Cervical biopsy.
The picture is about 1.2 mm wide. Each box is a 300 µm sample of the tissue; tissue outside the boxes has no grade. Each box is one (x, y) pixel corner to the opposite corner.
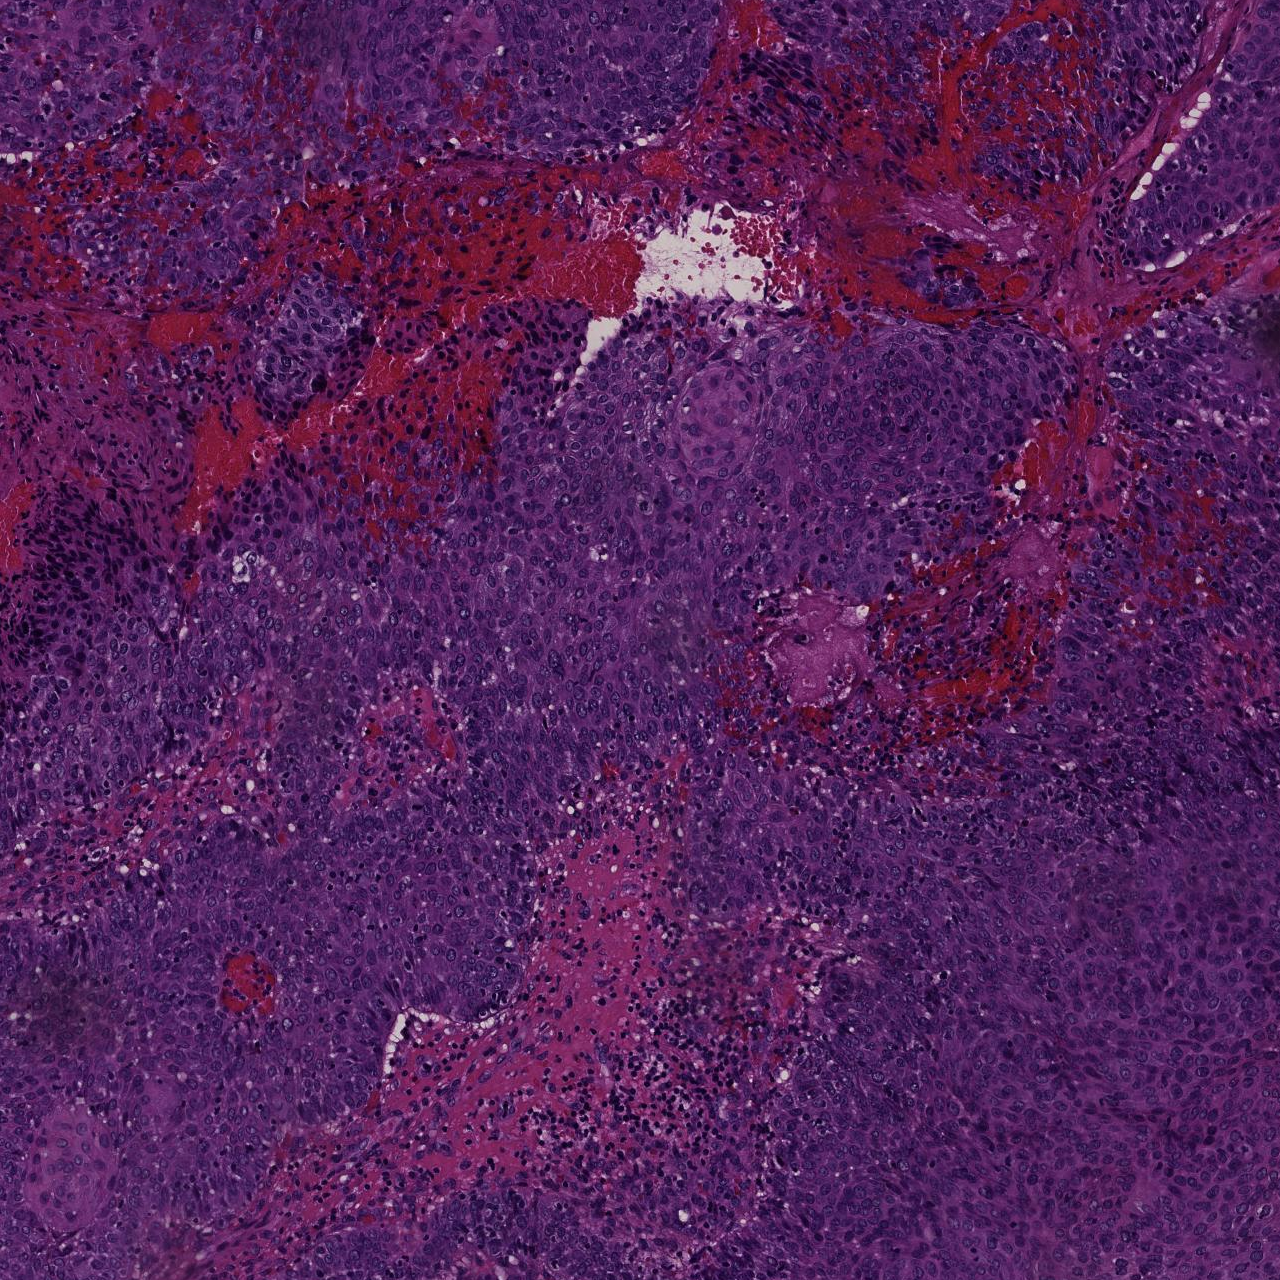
Invasive cancer (squamous carcinoma): (655, 492) to (986, 824)